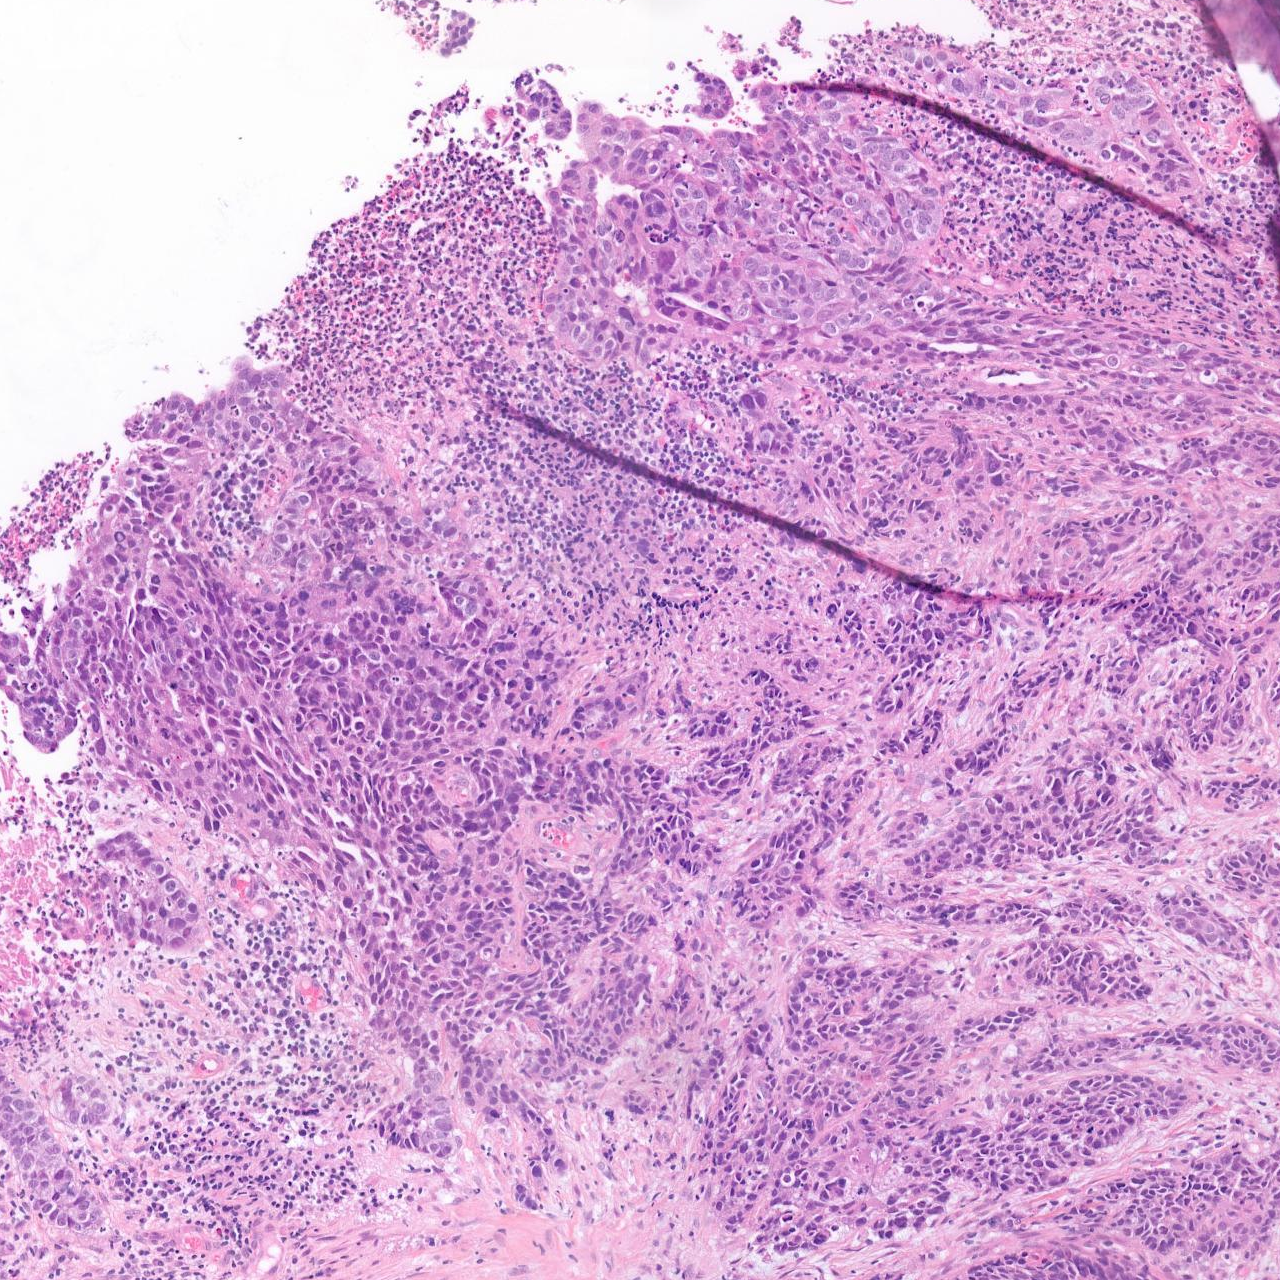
Biopsy of the uterine cervix.
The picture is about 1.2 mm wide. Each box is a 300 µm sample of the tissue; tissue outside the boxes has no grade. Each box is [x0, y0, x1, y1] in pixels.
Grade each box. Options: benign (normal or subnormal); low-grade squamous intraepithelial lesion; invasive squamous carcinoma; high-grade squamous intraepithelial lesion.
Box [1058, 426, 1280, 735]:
Invasive squamous carcinoma.
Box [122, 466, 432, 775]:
Invasive squamous carcinoma.
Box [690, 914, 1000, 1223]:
Invasive squamous carcinoma.